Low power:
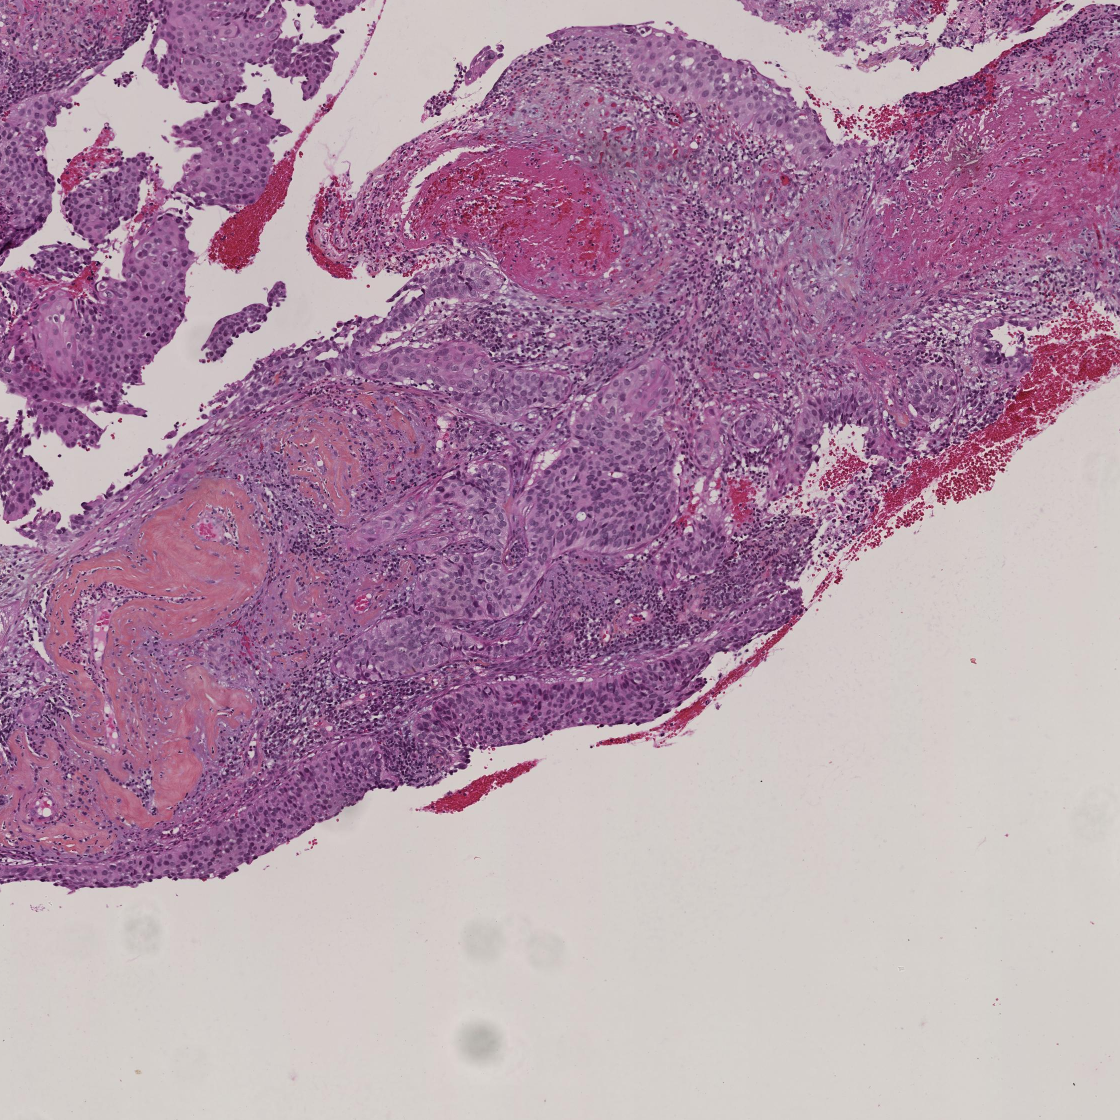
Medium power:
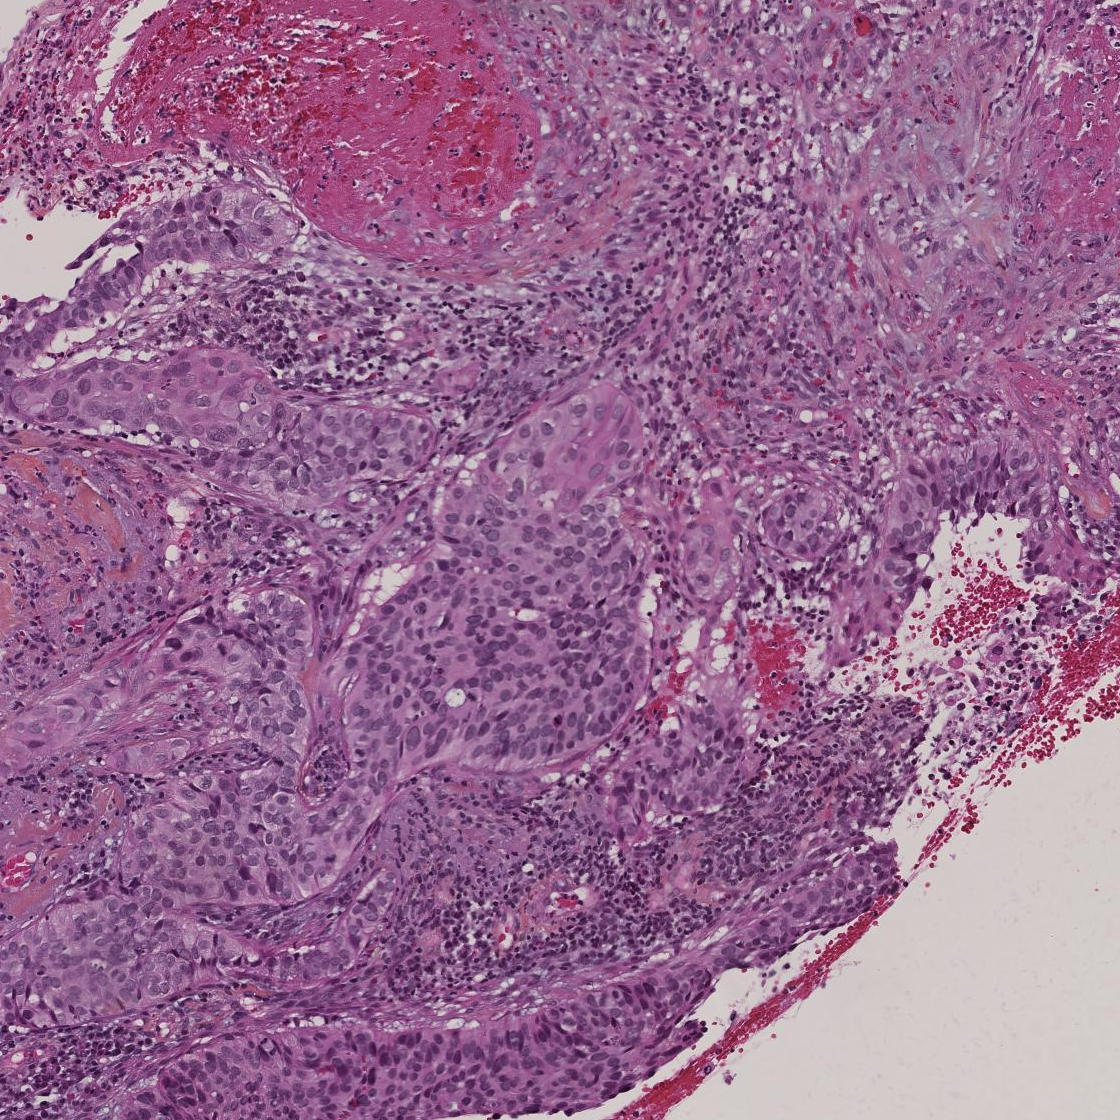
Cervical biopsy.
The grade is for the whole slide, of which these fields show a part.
Most severe finding on the slide: invasive cancer (squamous carcinoma).